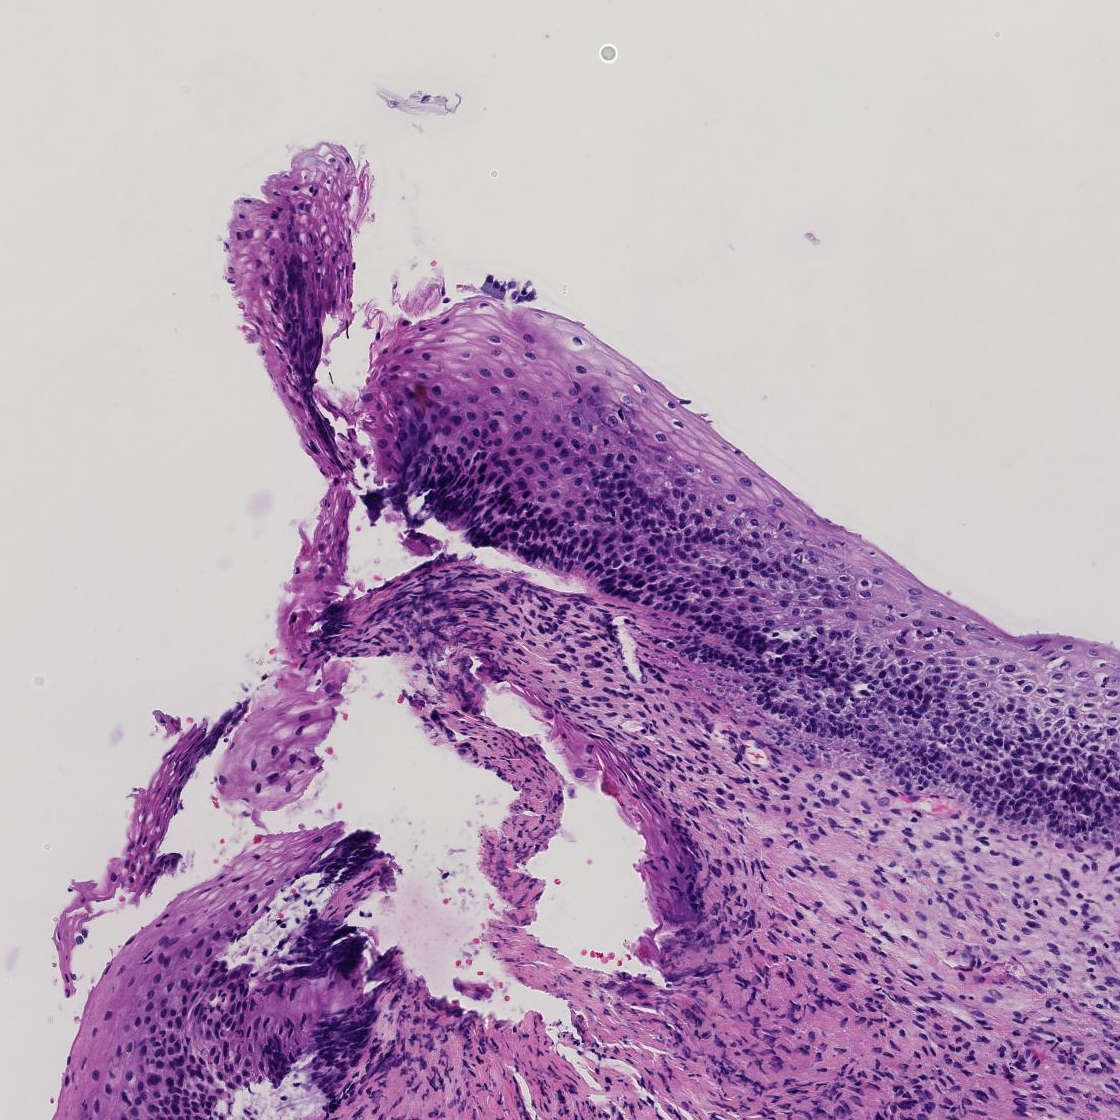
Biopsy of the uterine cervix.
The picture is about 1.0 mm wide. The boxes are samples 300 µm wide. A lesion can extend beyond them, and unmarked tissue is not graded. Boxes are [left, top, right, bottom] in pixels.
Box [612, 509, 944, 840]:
Benign (normal or subnormal).